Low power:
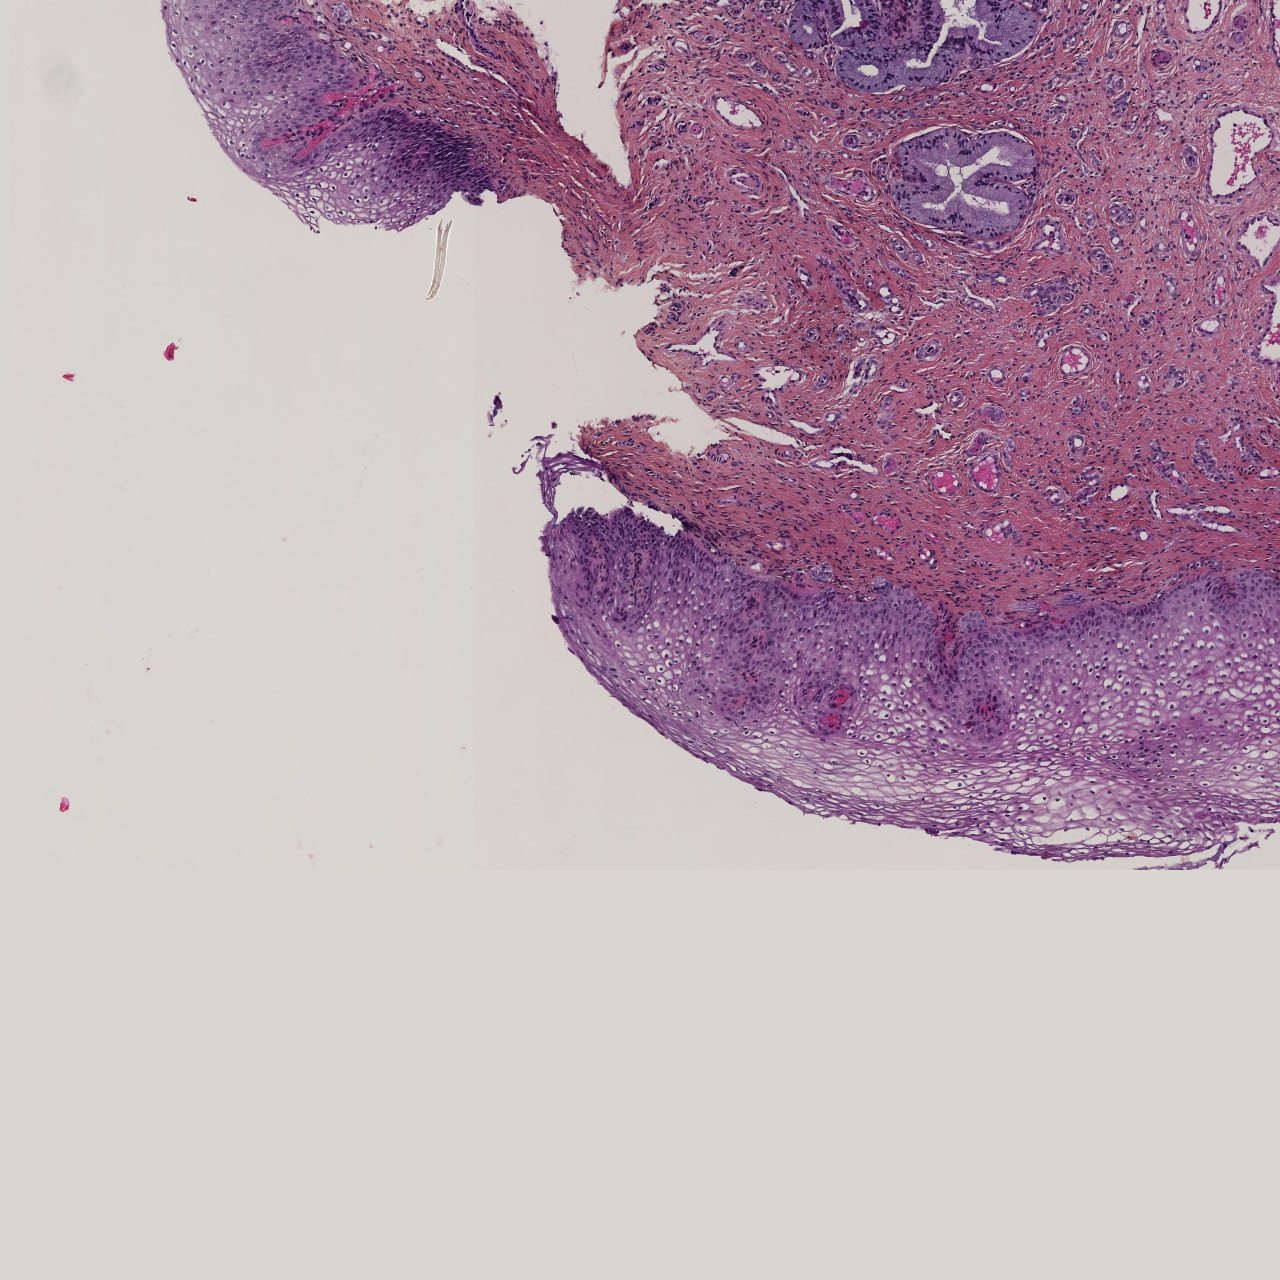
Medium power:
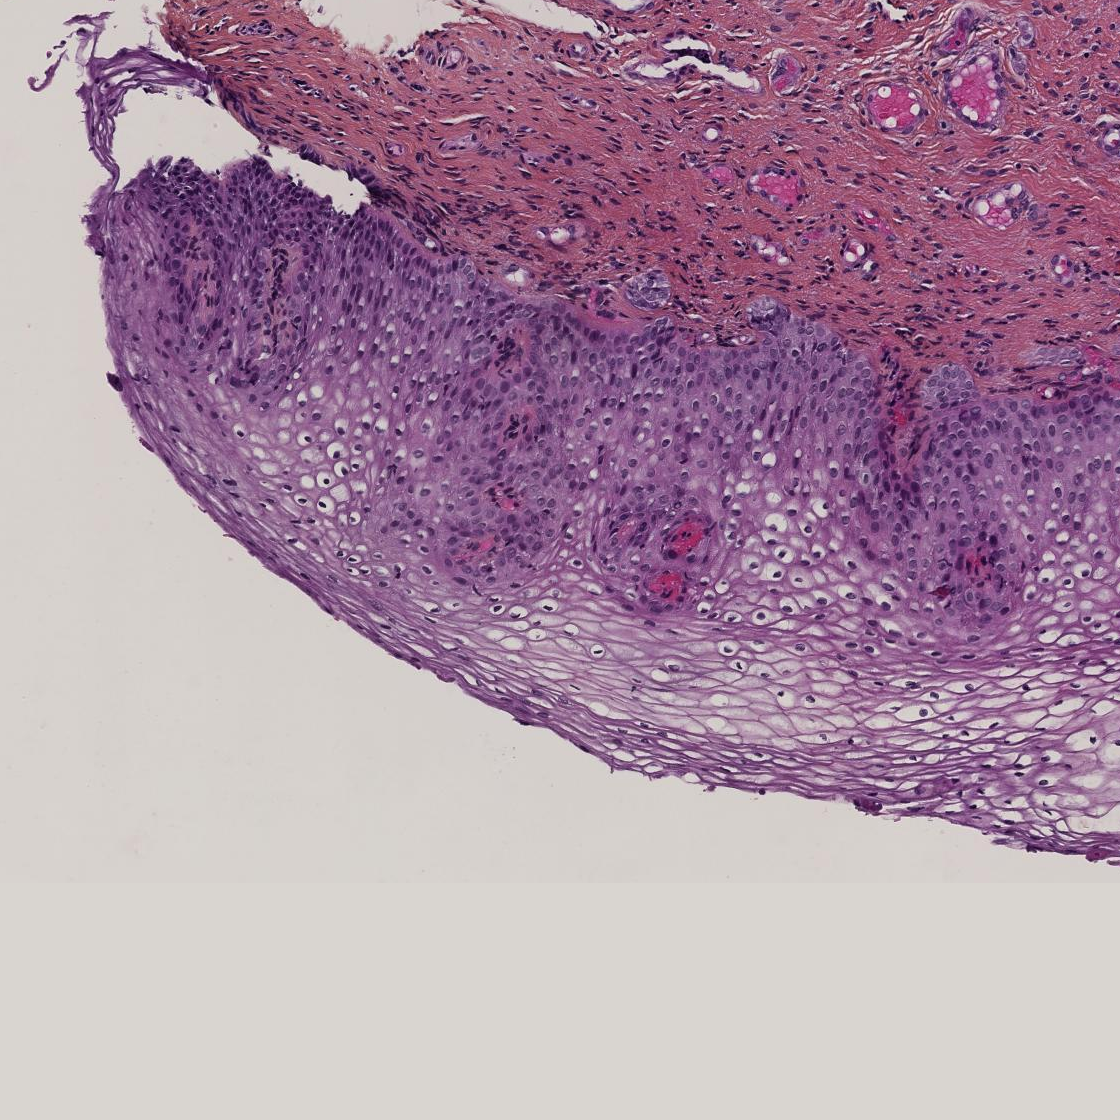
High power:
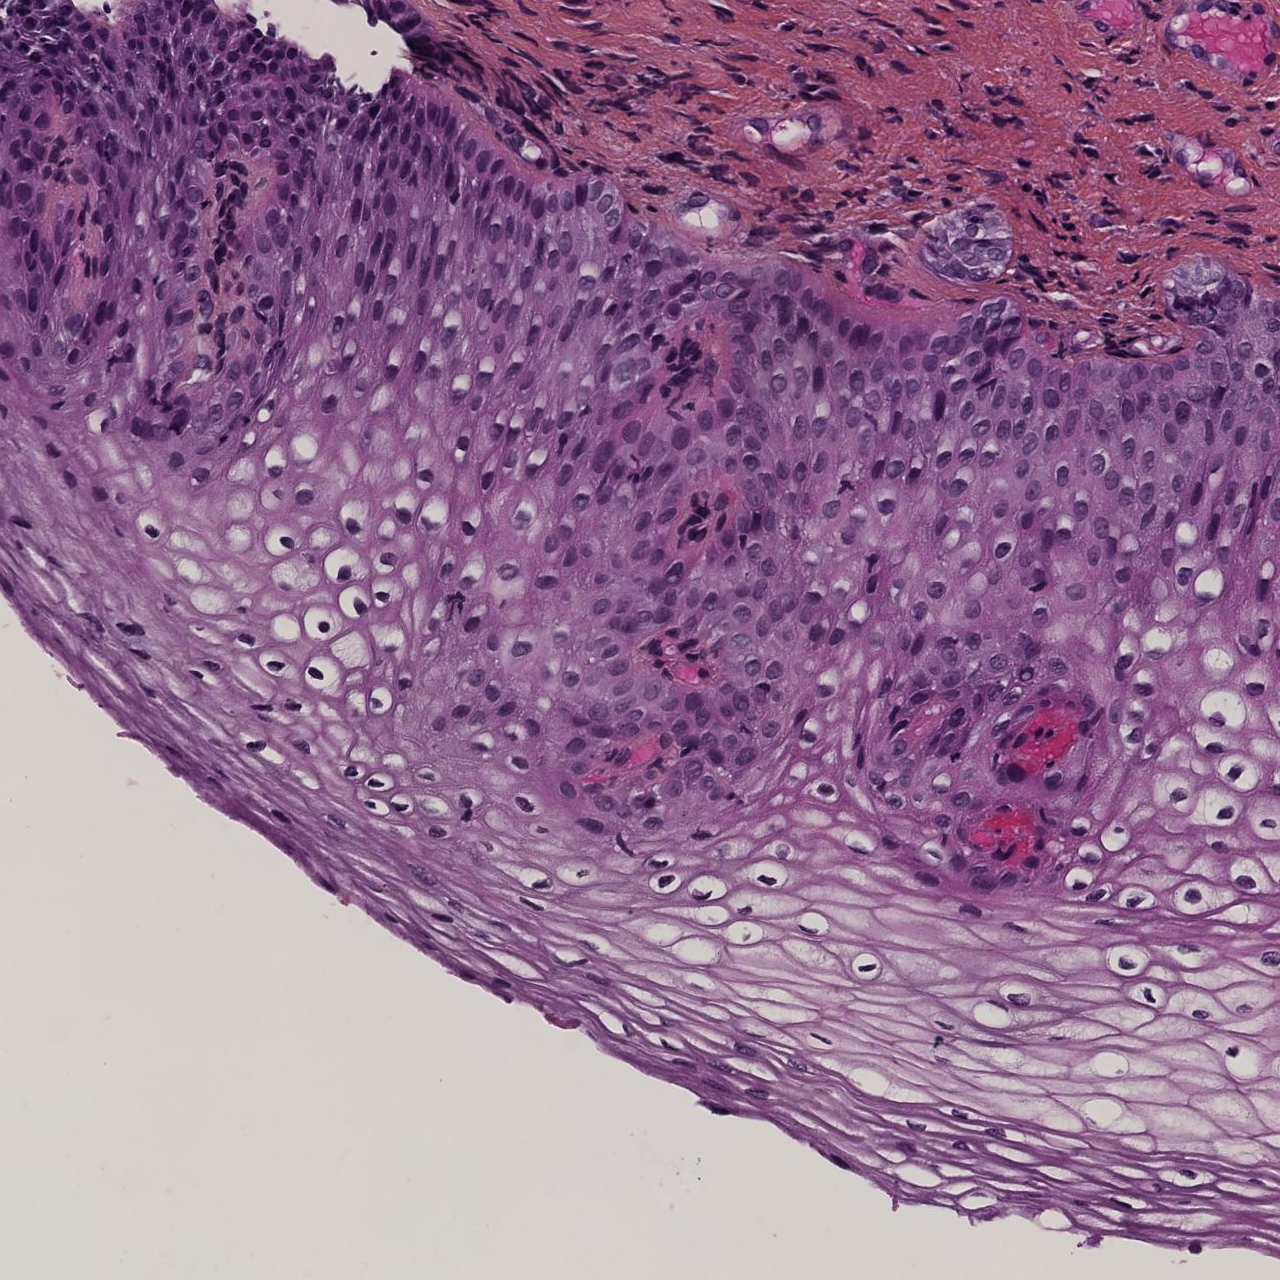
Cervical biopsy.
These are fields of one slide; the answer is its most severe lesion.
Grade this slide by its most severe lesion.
LSIL (low-grade squamous intraepithelial lesion).